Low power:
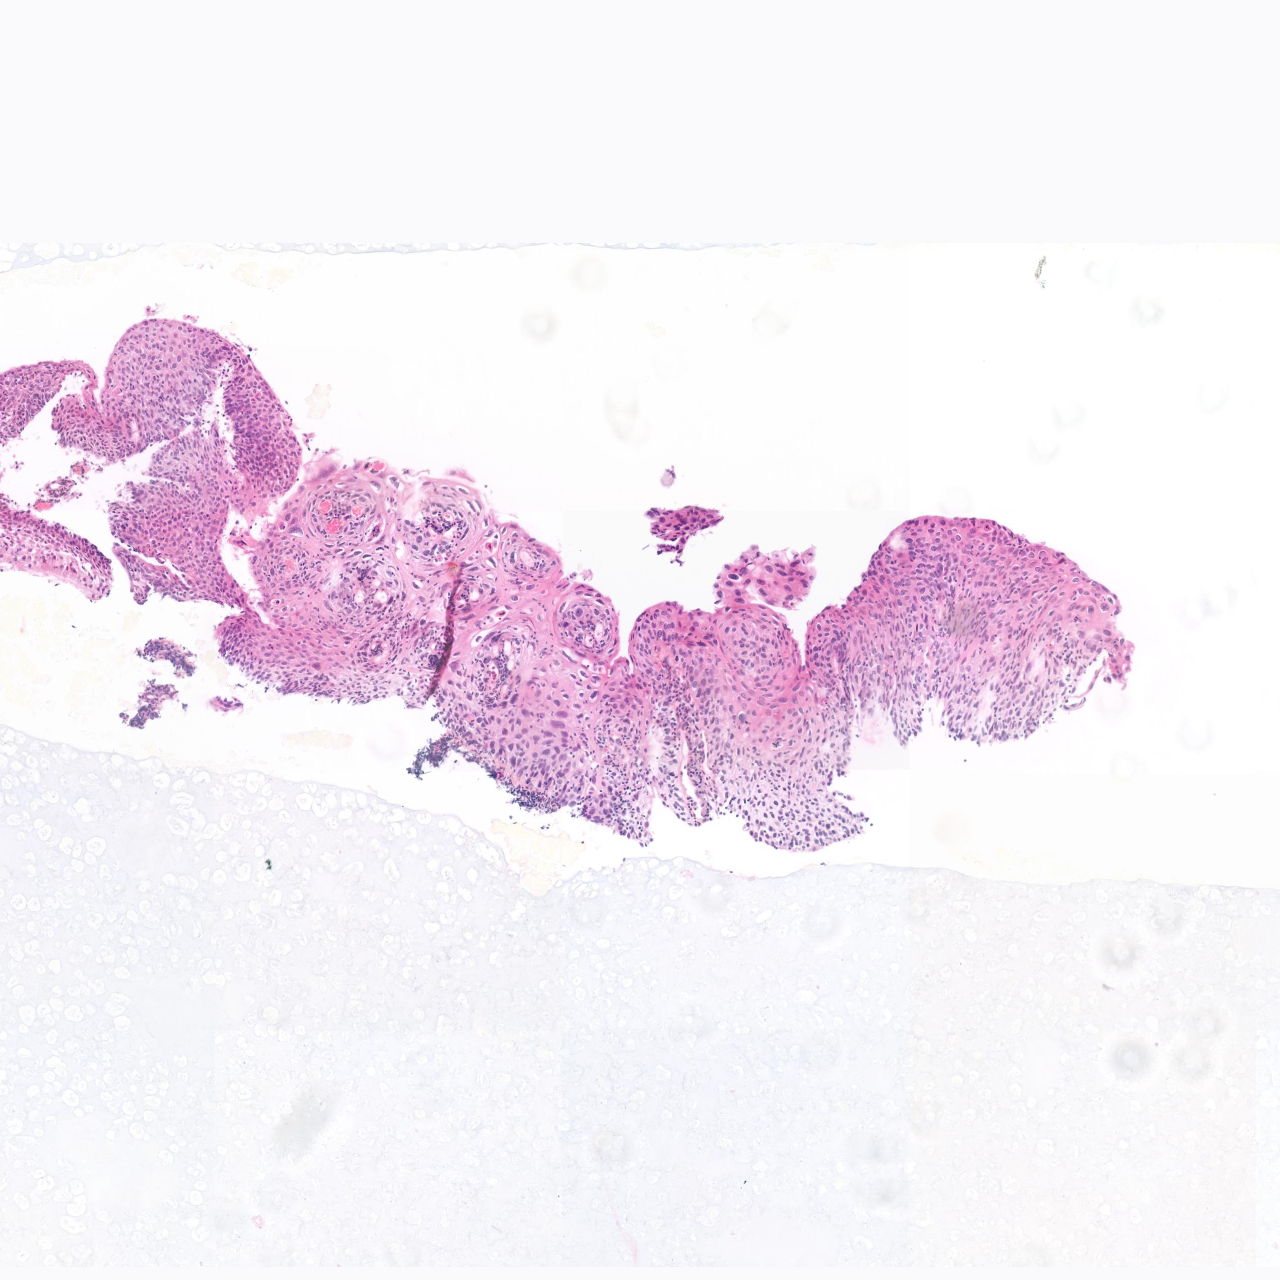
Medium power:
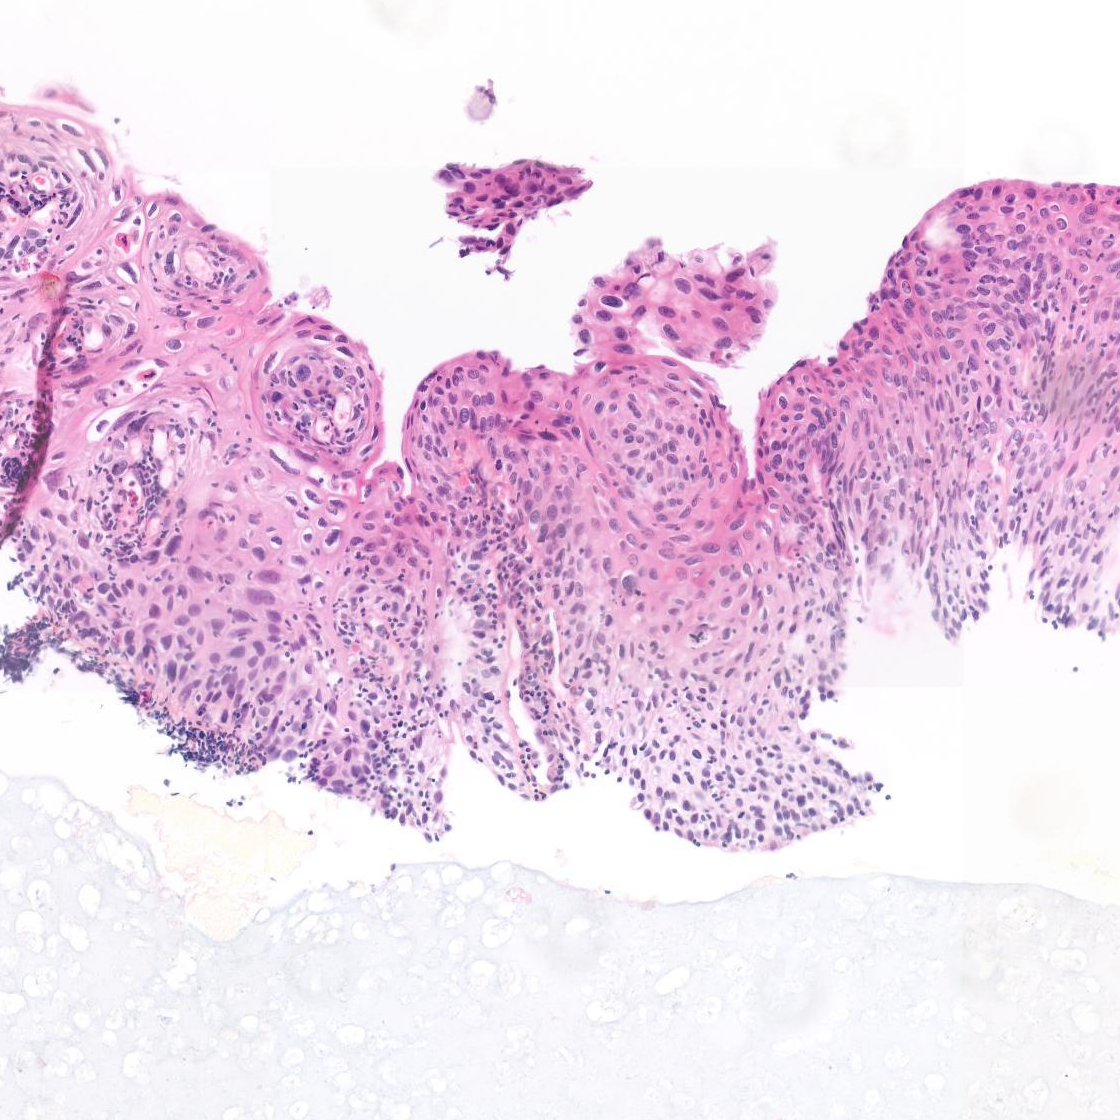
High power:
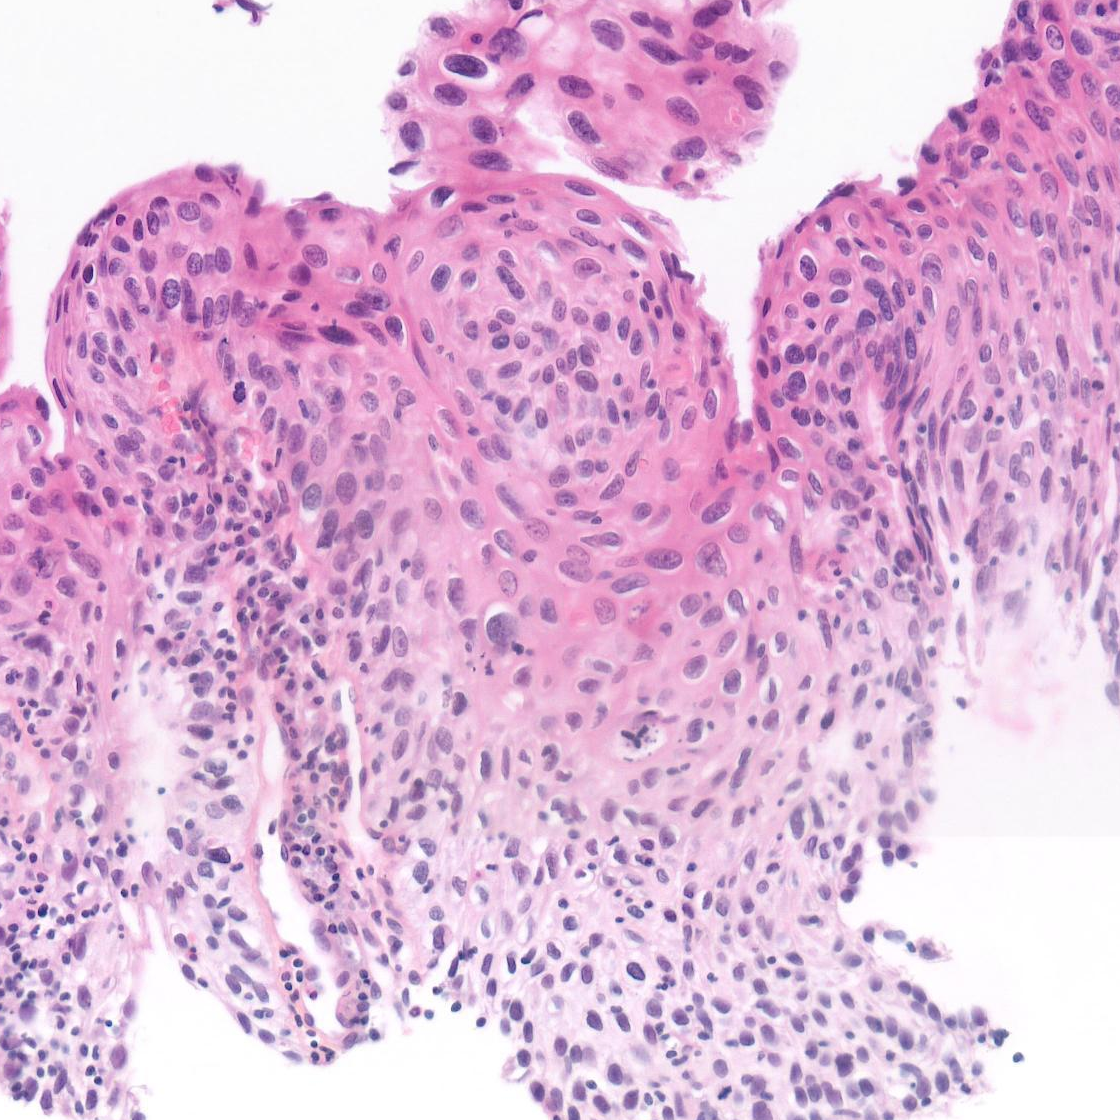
Cervical biopsy.
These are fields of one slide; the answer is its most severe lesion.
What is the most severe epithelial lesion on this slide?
HSIL (high-grade squamous intraepithelial lesion).